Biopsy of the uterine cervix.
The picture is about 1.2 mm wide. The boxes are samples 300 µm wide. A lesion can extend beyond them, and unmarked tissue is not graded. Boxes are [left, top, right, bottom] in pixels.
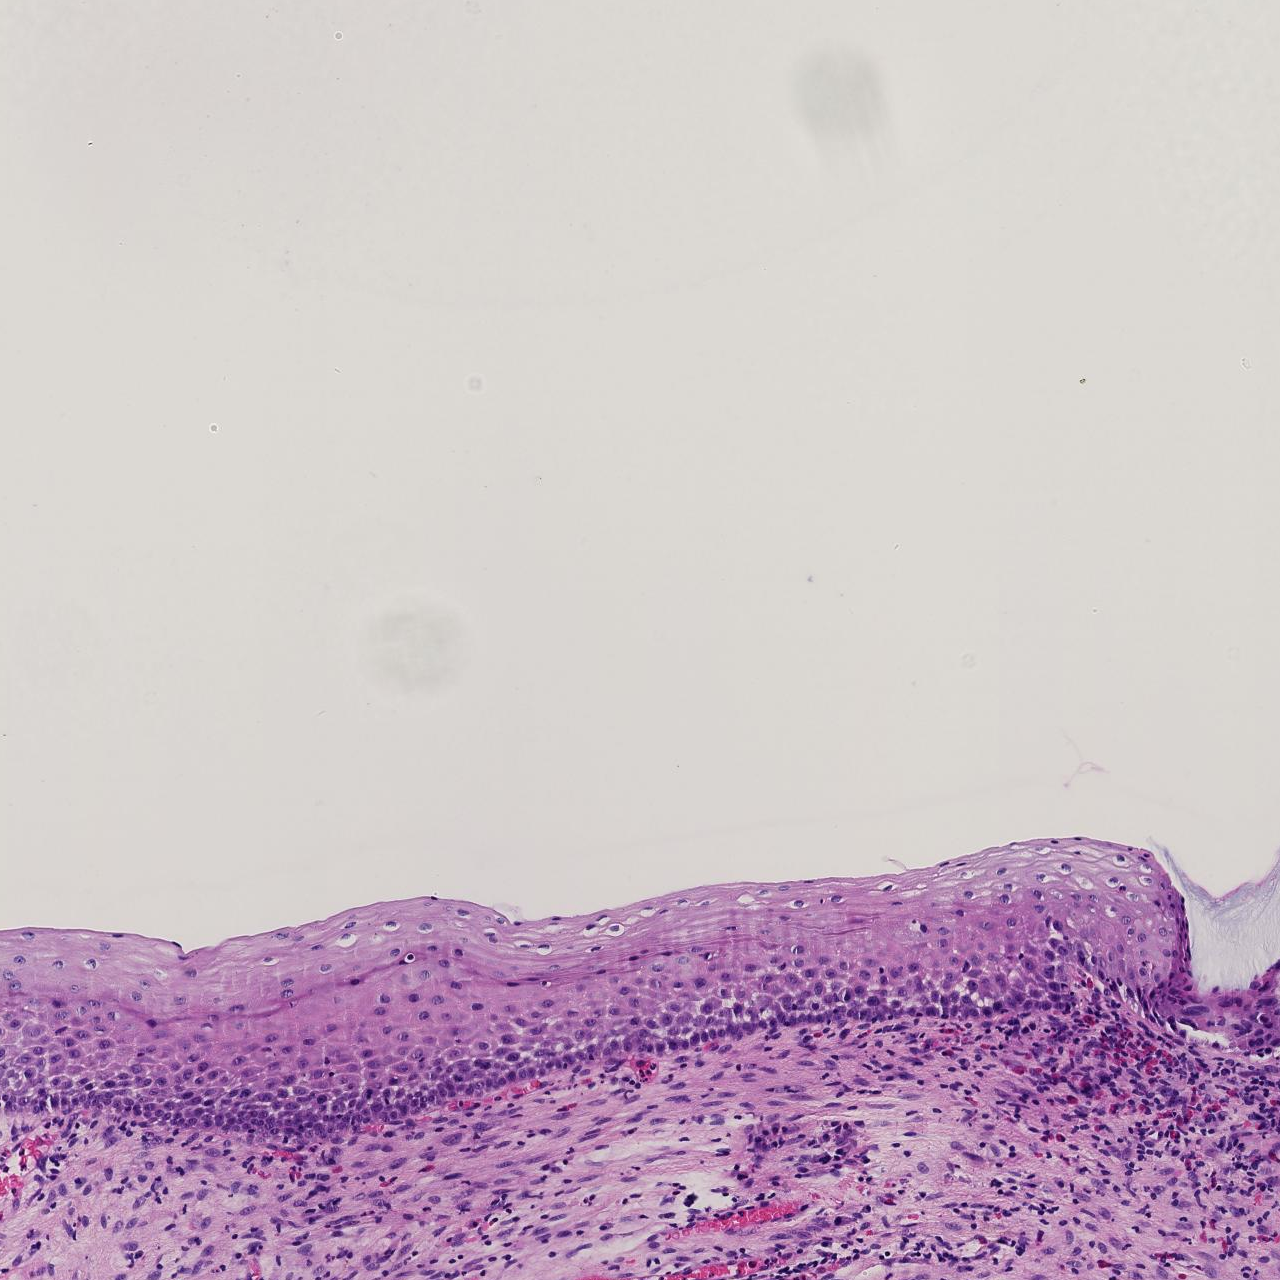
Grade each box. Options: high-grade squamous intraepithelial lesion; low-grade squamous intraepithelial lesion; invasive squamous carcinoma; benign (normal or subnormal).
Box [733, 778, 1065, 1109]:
Benign (normal or subnormal).